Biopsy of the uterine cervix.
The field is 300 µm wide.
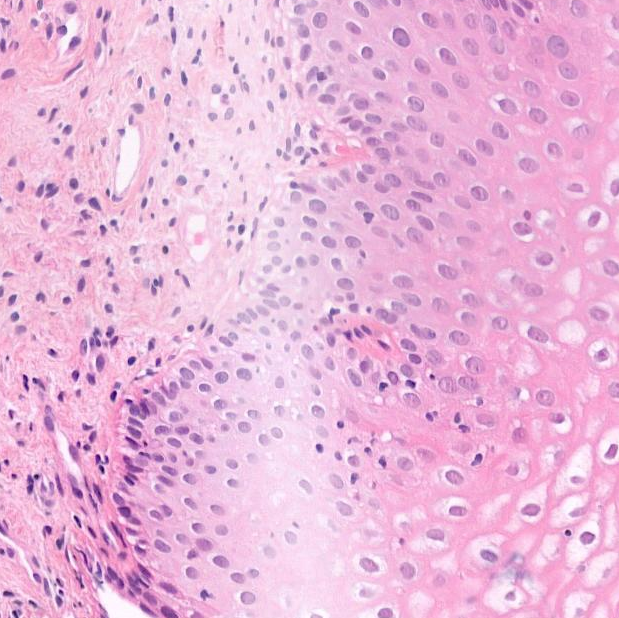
LSIL (low-grade squamous intraepithelial lesion).